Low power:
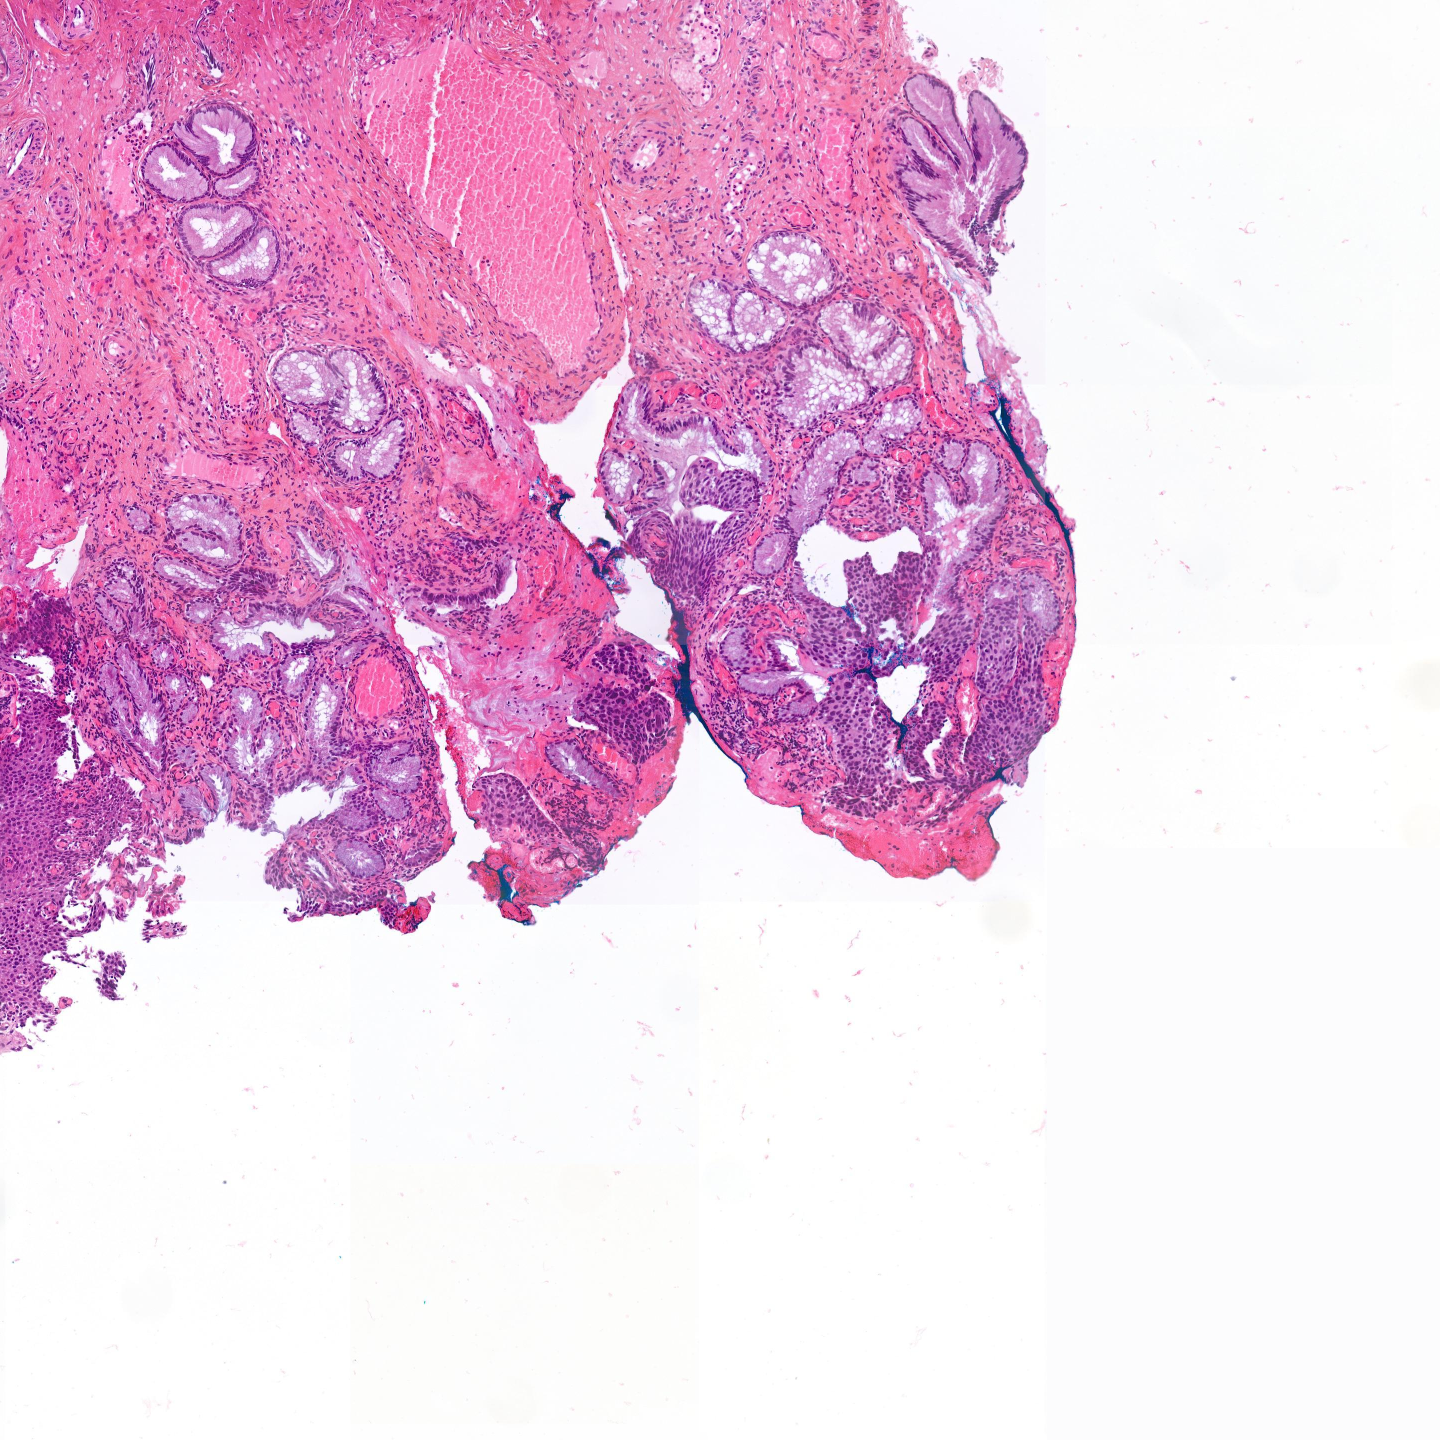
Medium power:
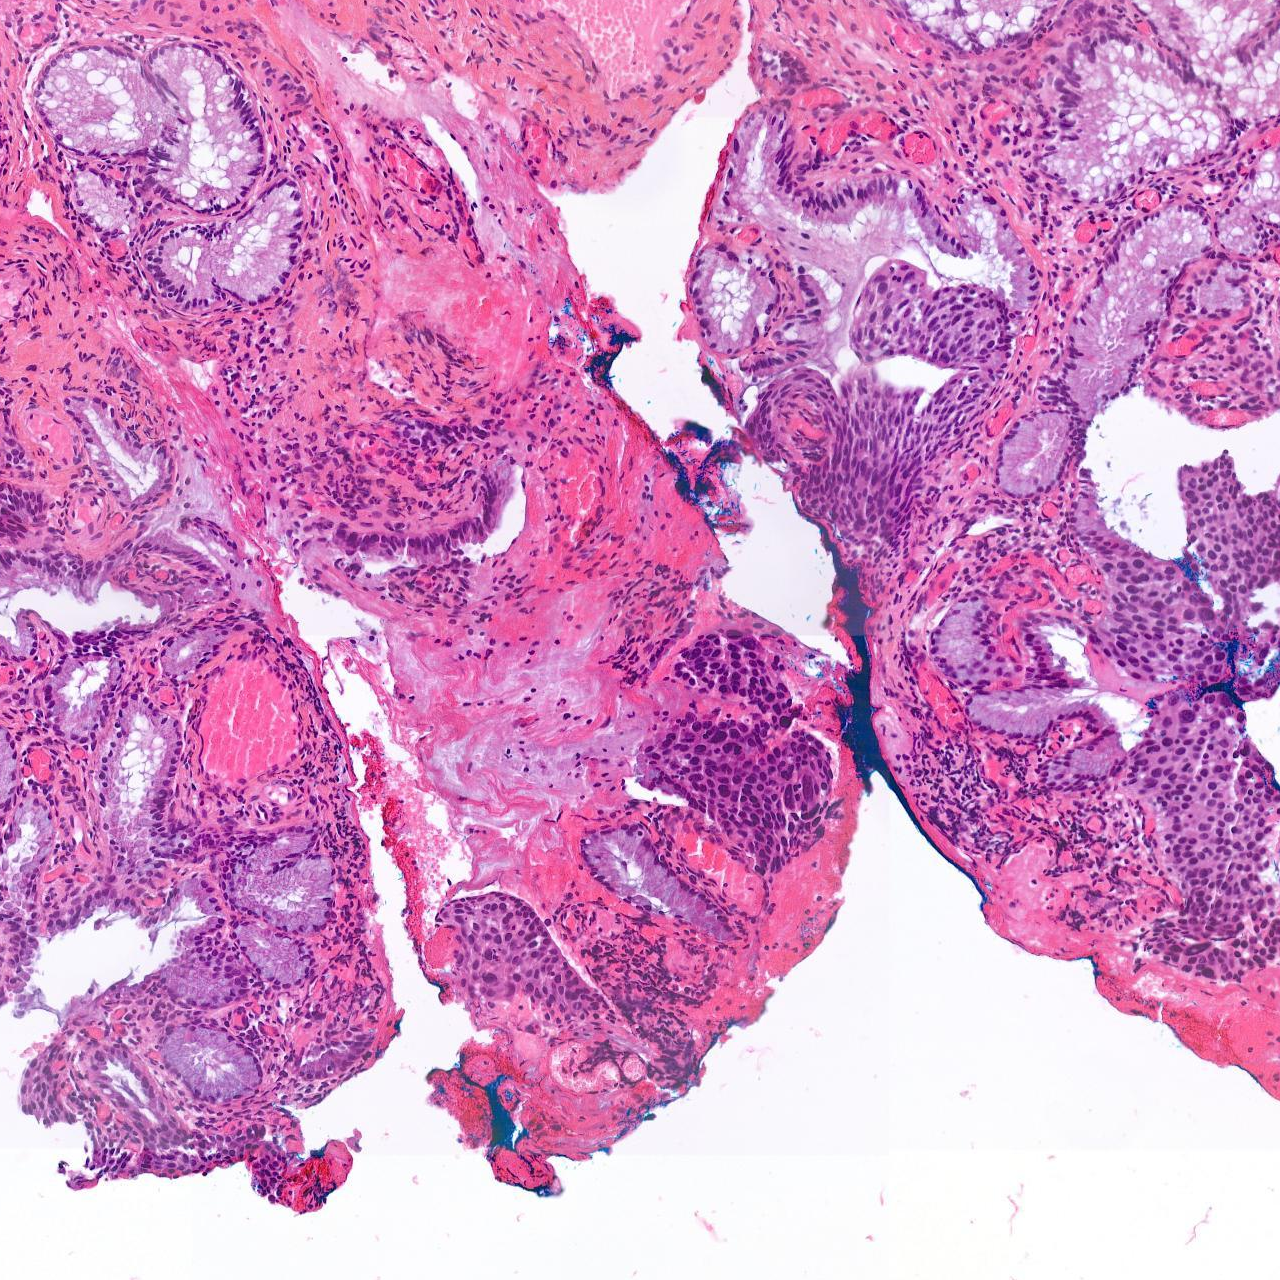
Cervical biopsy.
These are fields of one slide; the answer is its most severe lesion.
High-grade squamous intraepithelial lesion.